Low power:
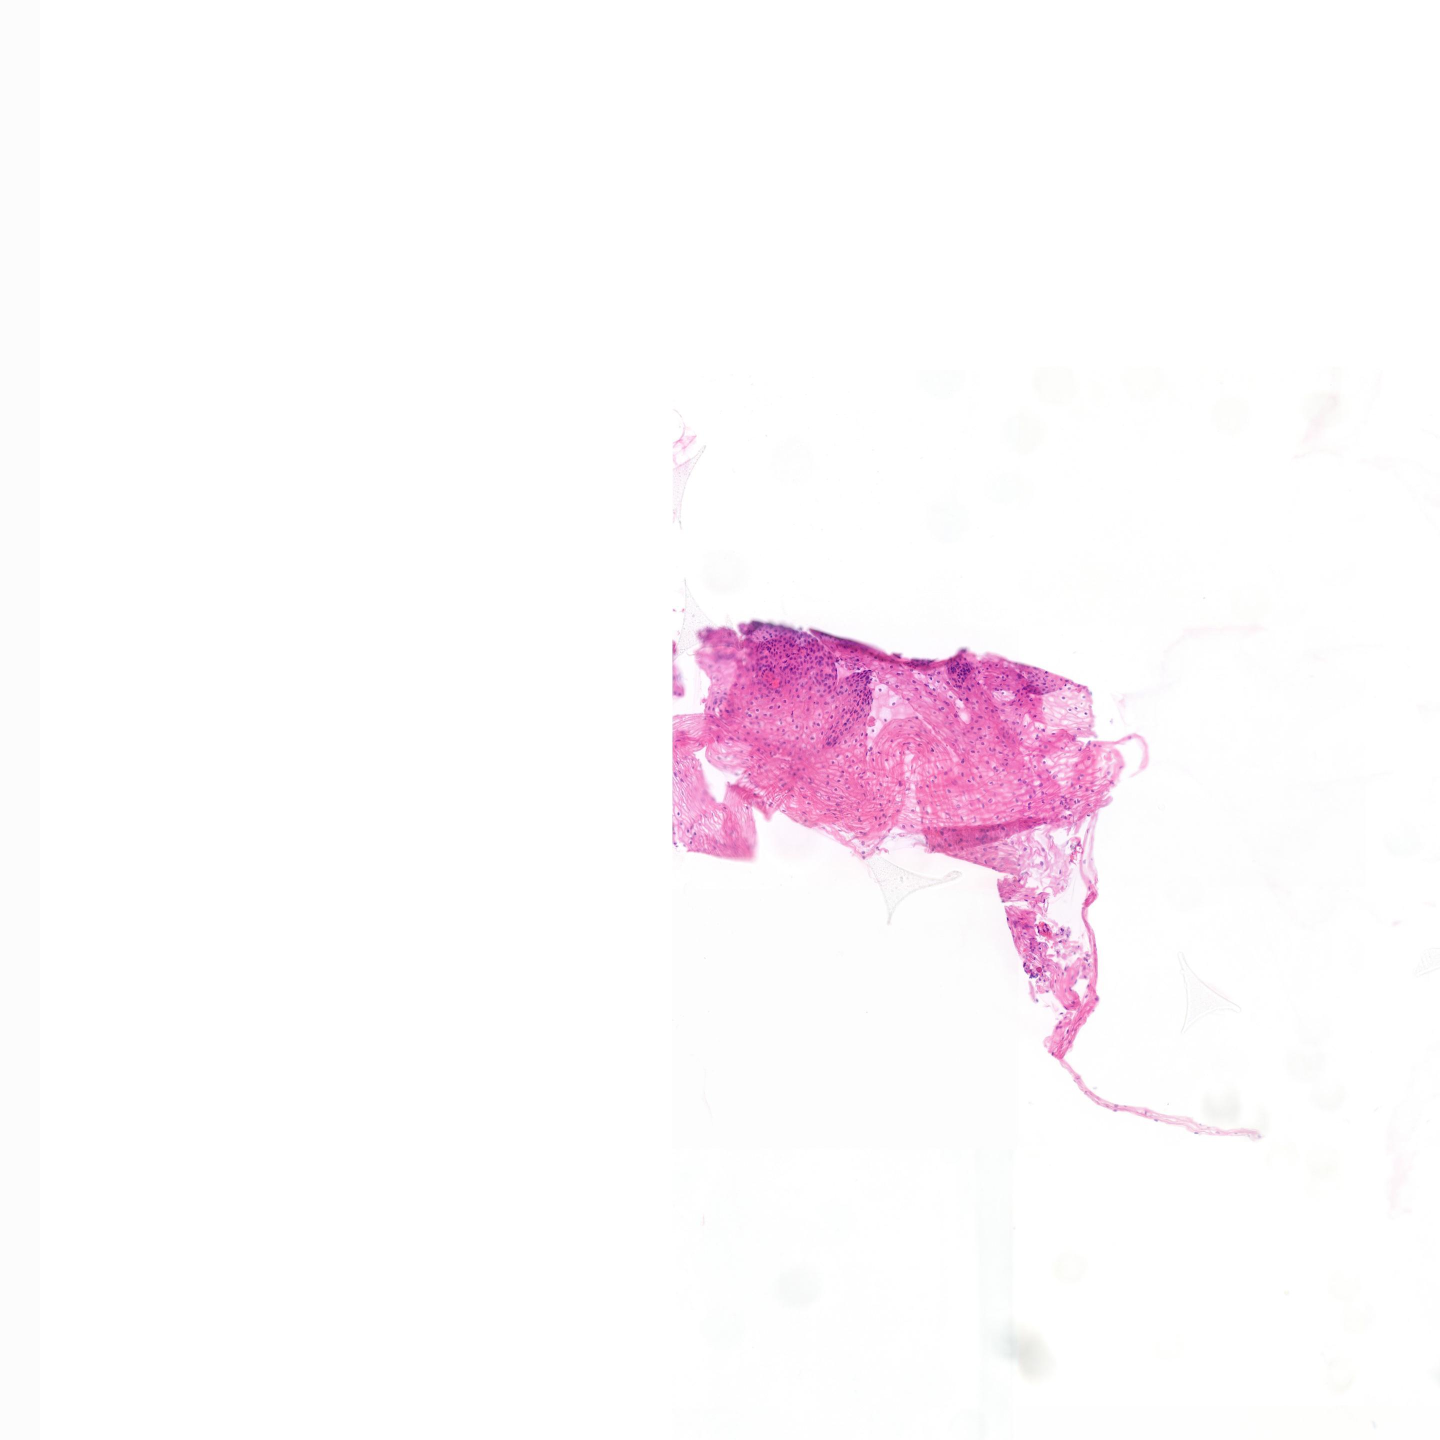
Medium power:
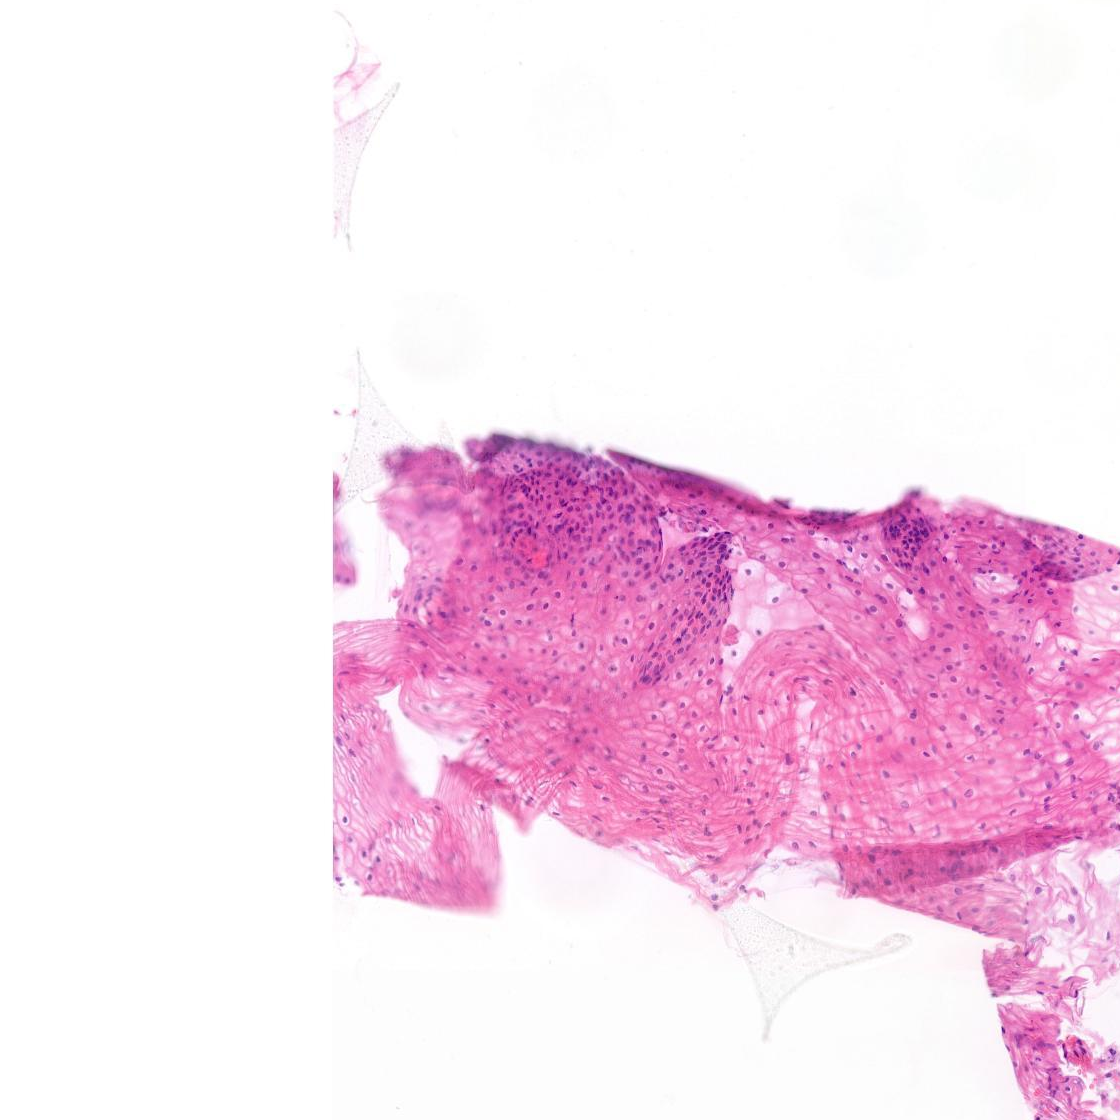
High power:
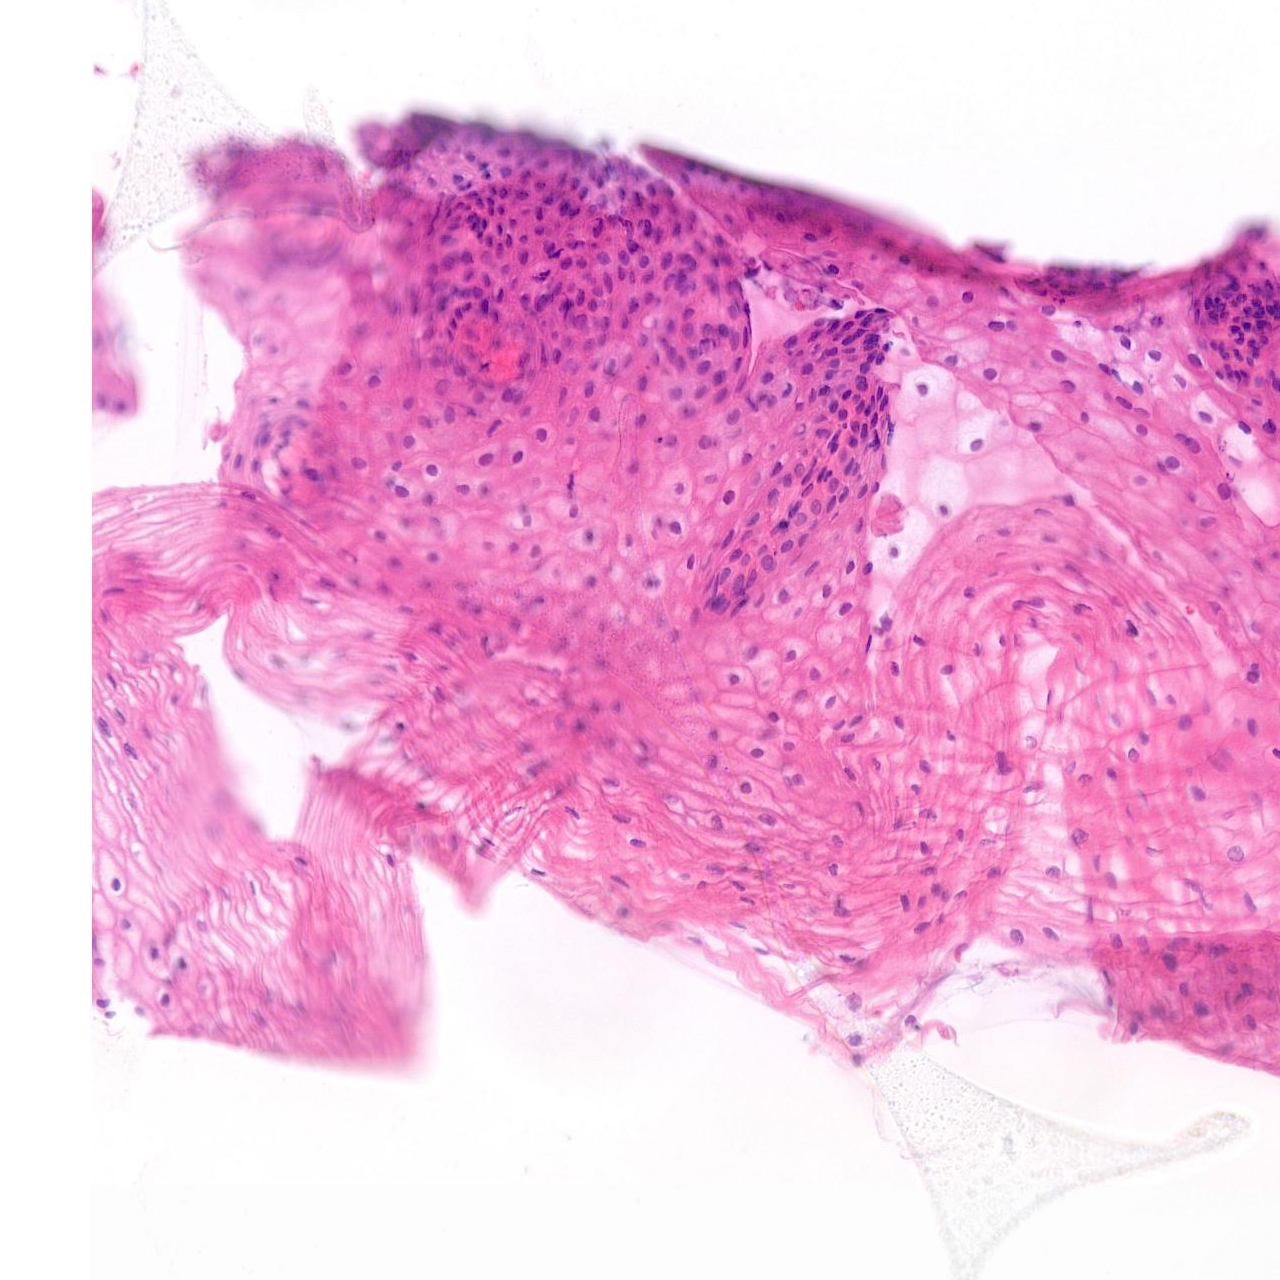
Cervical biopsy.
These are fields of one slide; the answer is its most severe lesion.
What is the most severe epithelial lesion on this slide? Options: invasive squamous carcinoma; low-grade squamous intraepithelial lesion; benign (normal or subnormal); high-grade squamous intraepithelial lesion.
Benign (normal or subnormal).